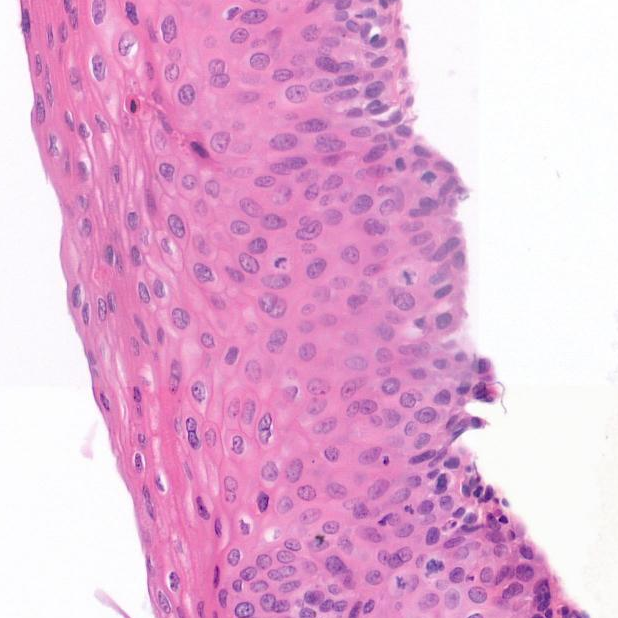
Biopsy of the uterine cervix.
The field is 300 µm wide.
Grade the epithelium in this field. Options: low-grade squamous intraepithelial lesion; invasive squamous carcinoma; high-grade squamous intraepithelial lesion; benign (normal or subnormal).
Low-grade squamous intraepithelial lesion.